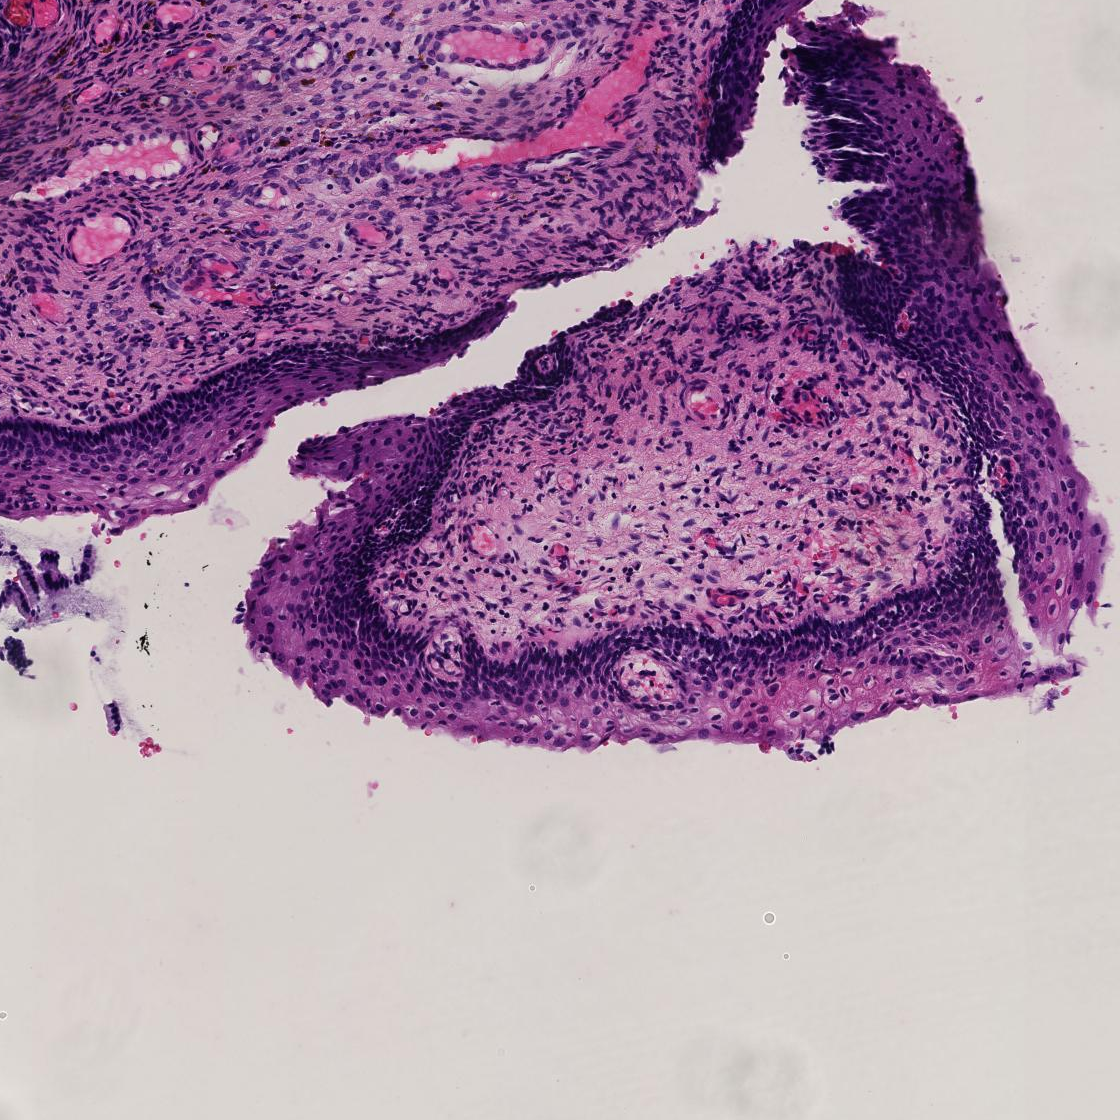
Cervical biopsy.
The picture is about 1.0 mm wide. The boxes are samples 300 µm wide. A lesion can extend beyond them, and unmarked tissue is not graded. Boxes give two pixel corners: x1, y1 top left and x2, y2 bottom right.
Low-grade squamous intraepithelial lesion: x1=622 y1=504 x2=953 y2=836